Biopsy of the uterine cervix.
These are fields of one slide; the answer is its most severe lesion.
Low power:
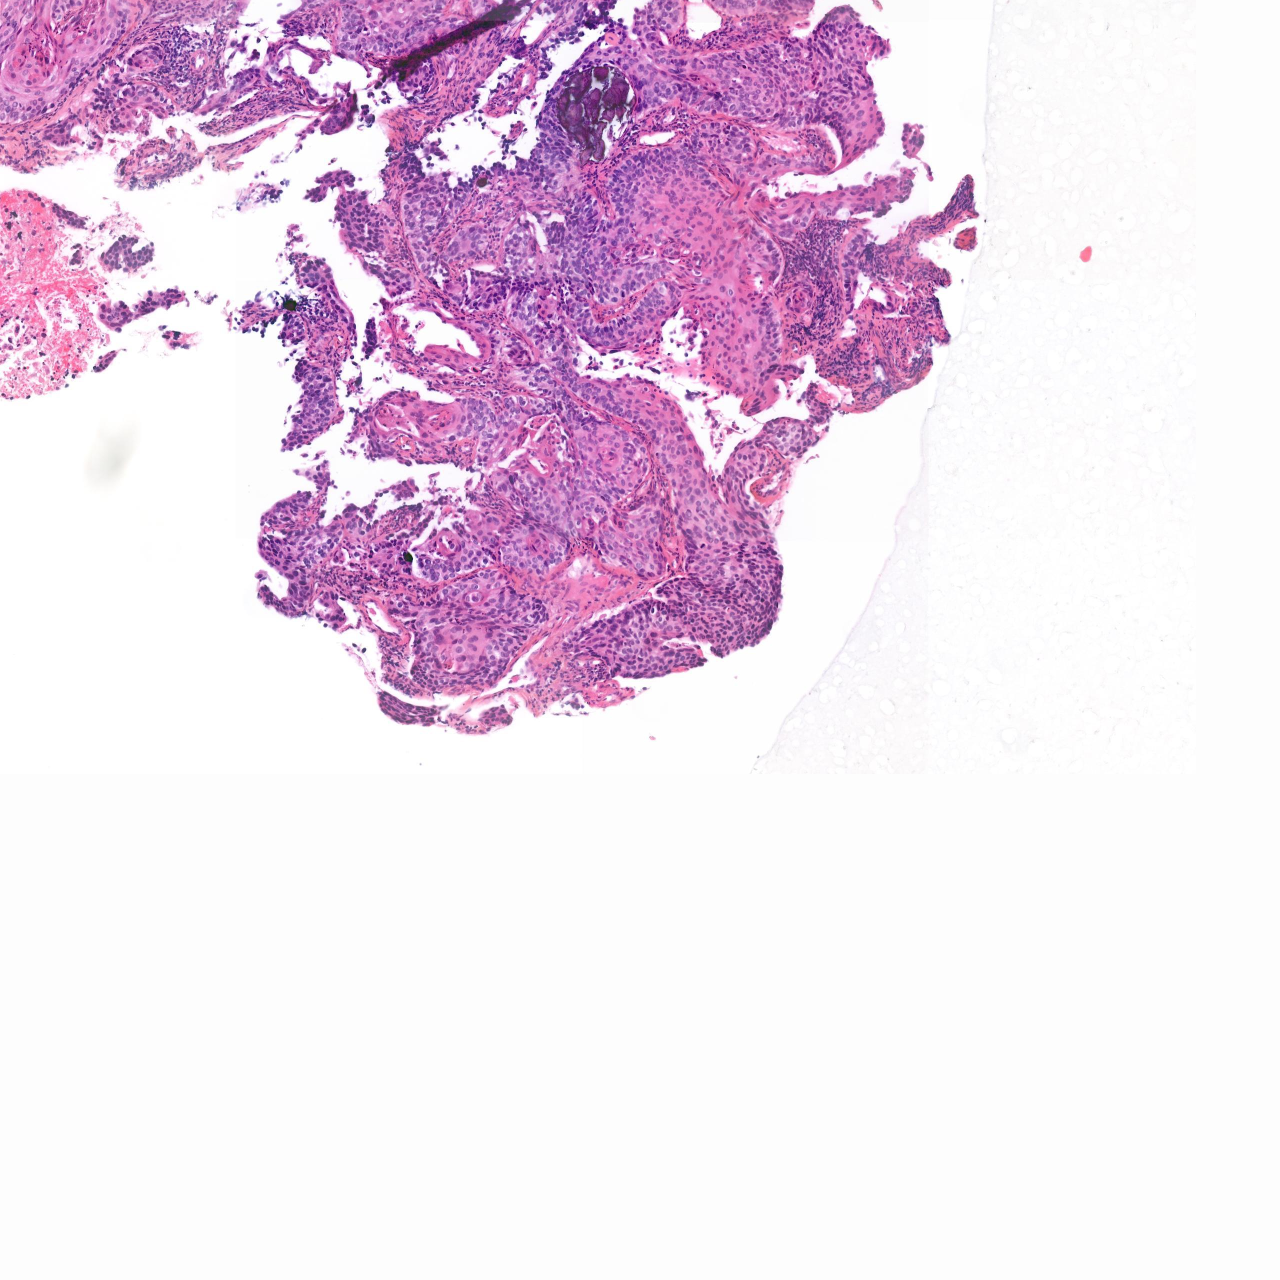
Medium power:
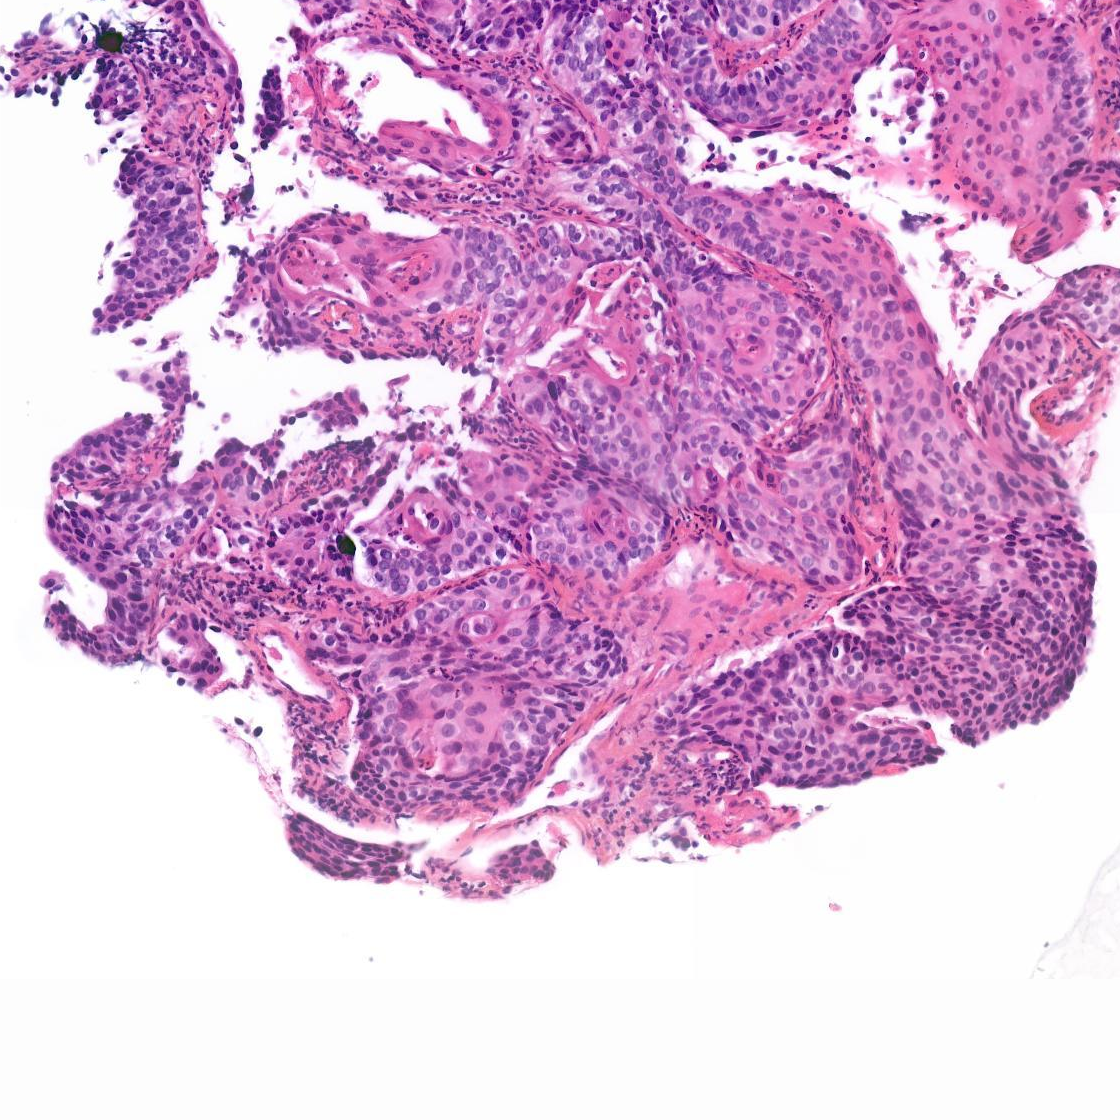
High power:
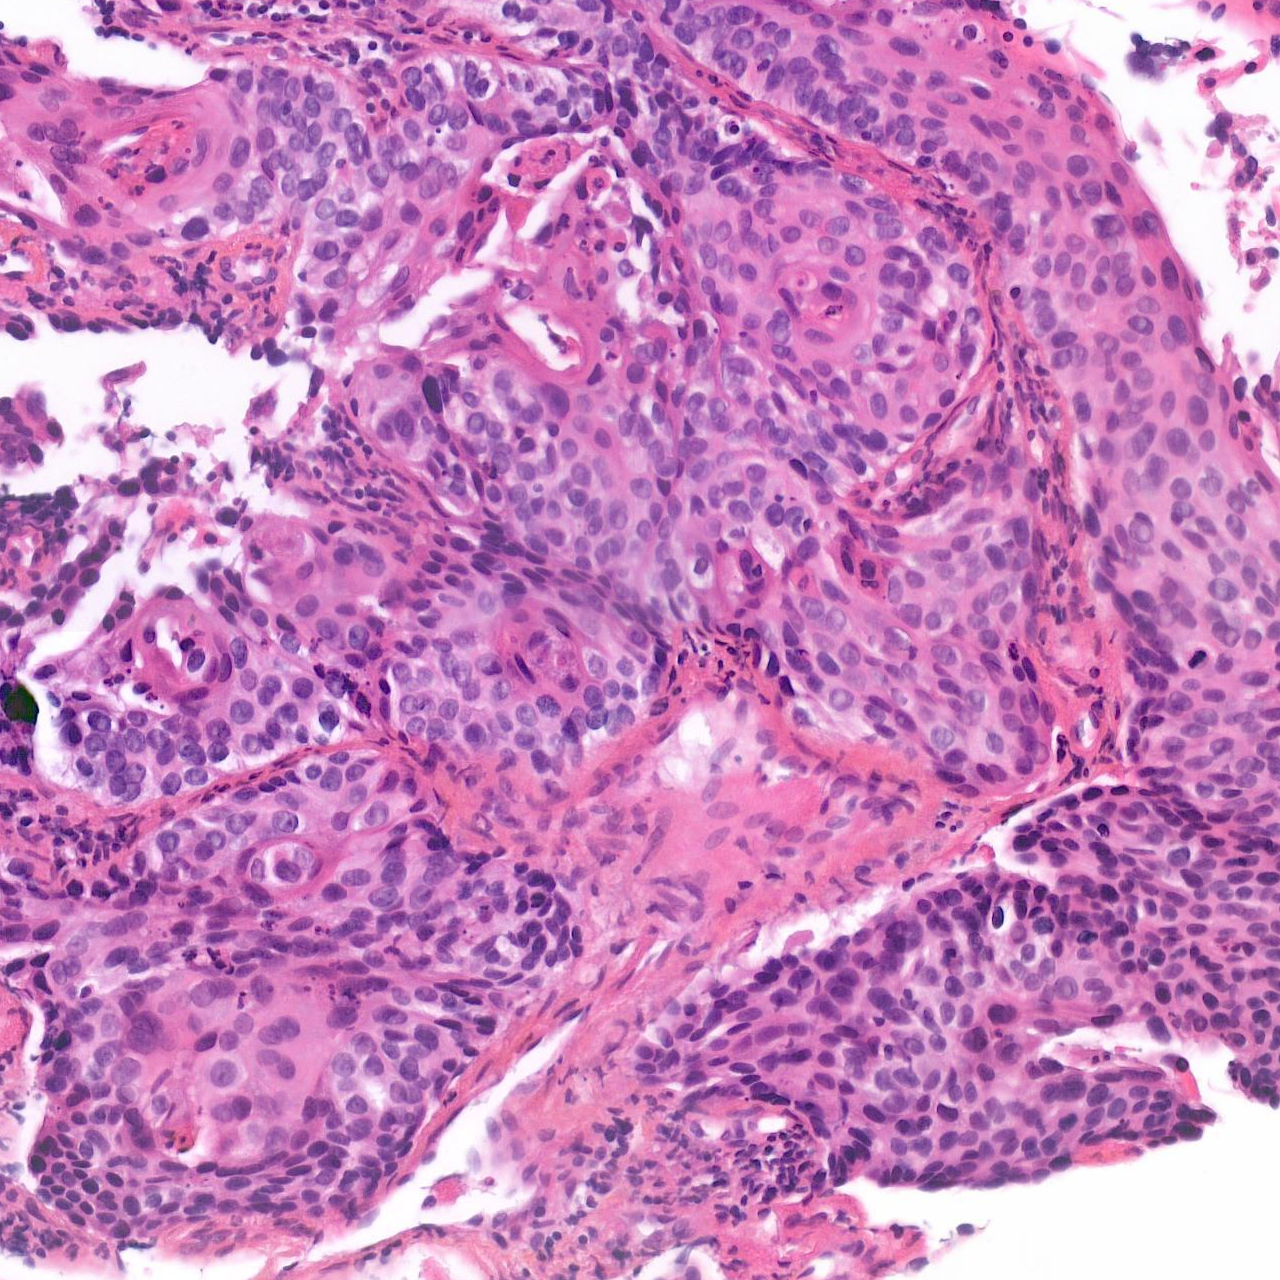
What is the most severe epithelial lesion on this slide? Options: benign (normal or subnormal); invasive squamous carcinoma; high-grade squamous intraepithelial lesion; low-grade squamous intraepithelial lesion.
Invasive squamous carcinoma.